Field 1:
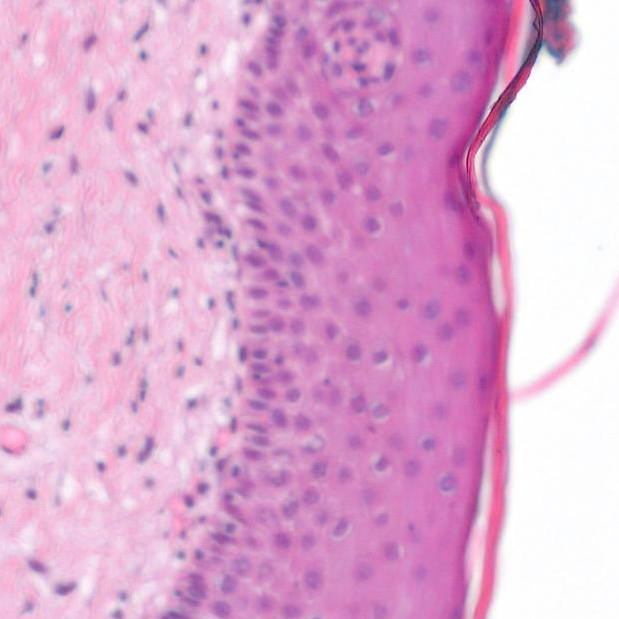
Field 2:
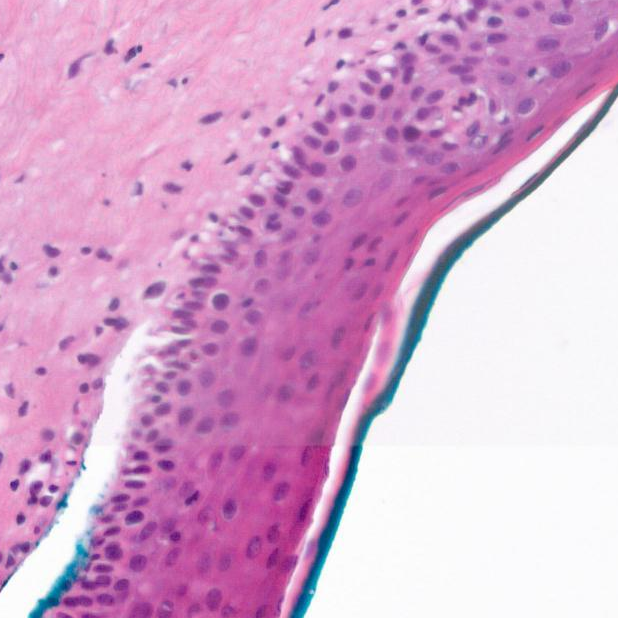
Cervical biopsy.
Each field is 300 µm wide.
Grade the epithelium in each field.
Field 1: benign (normal or subnormal).
Field 2: benign (normal or subnormal).